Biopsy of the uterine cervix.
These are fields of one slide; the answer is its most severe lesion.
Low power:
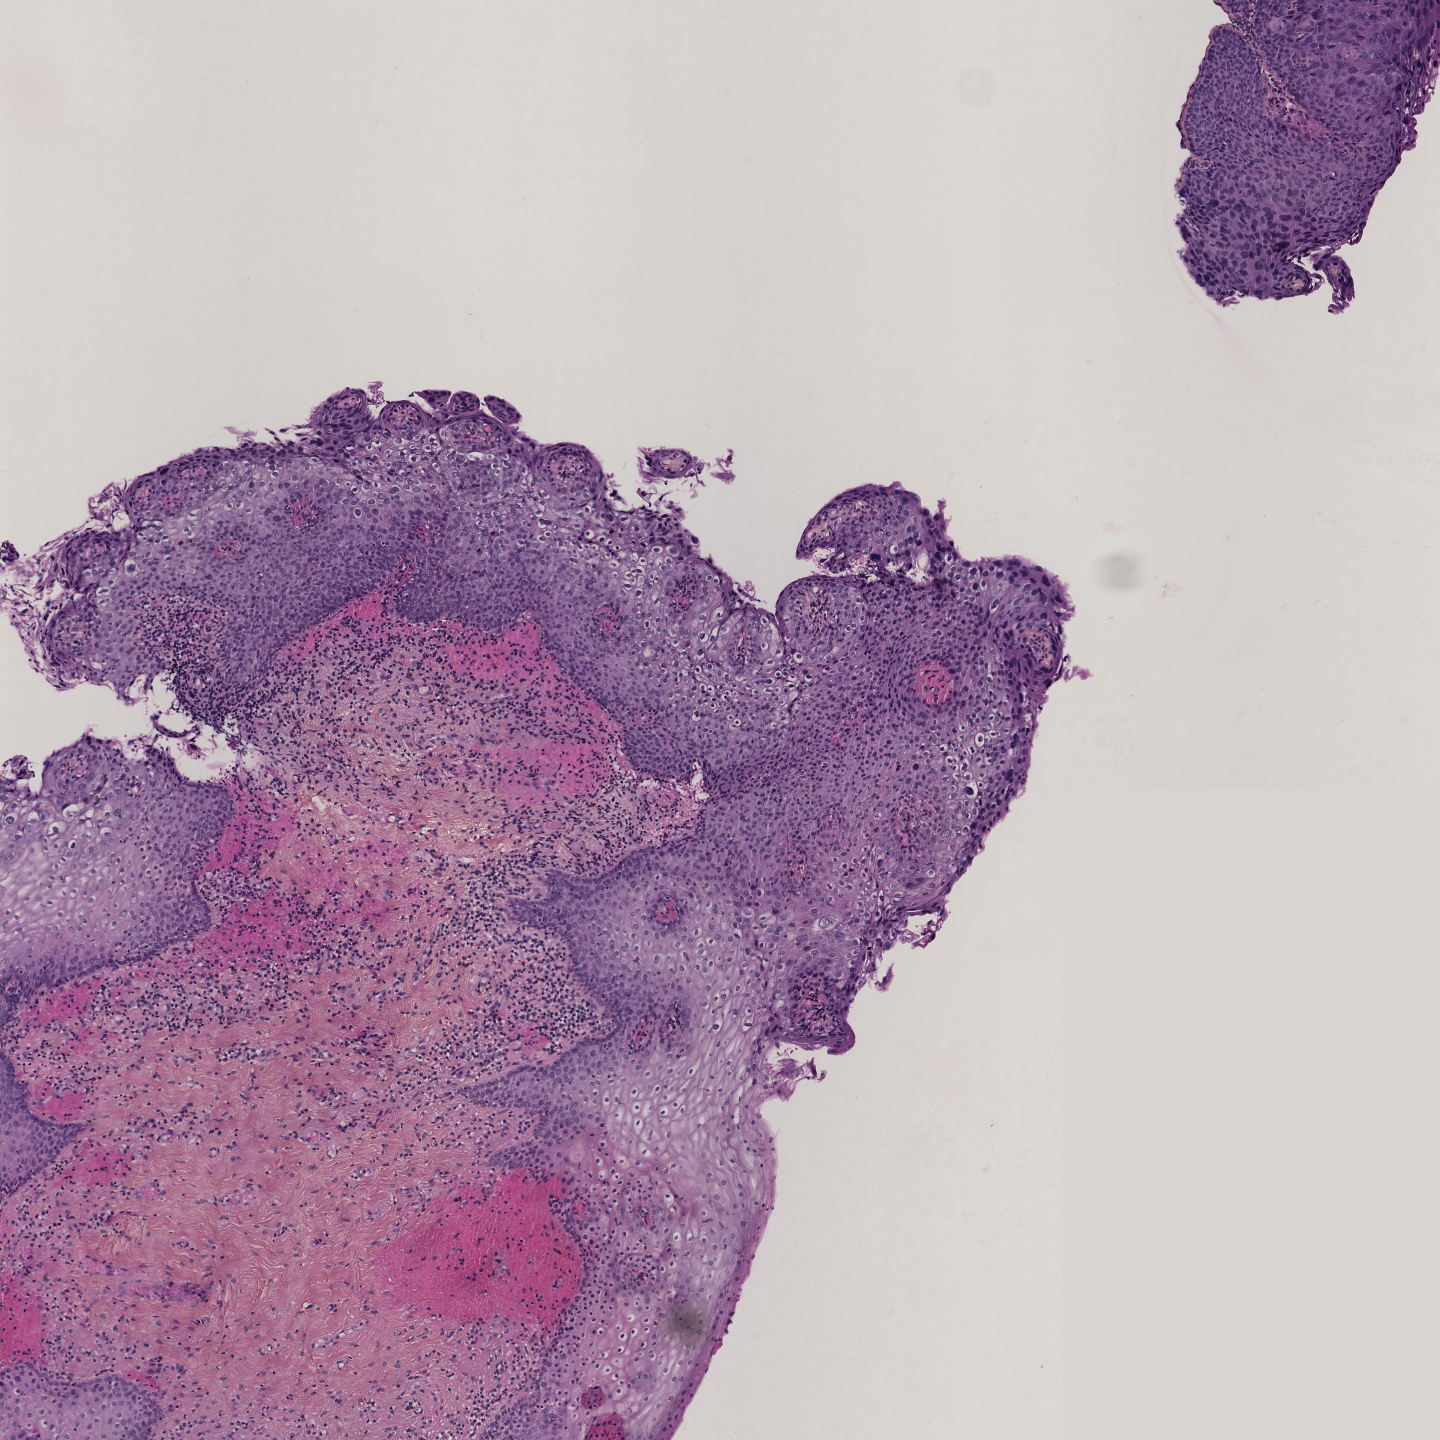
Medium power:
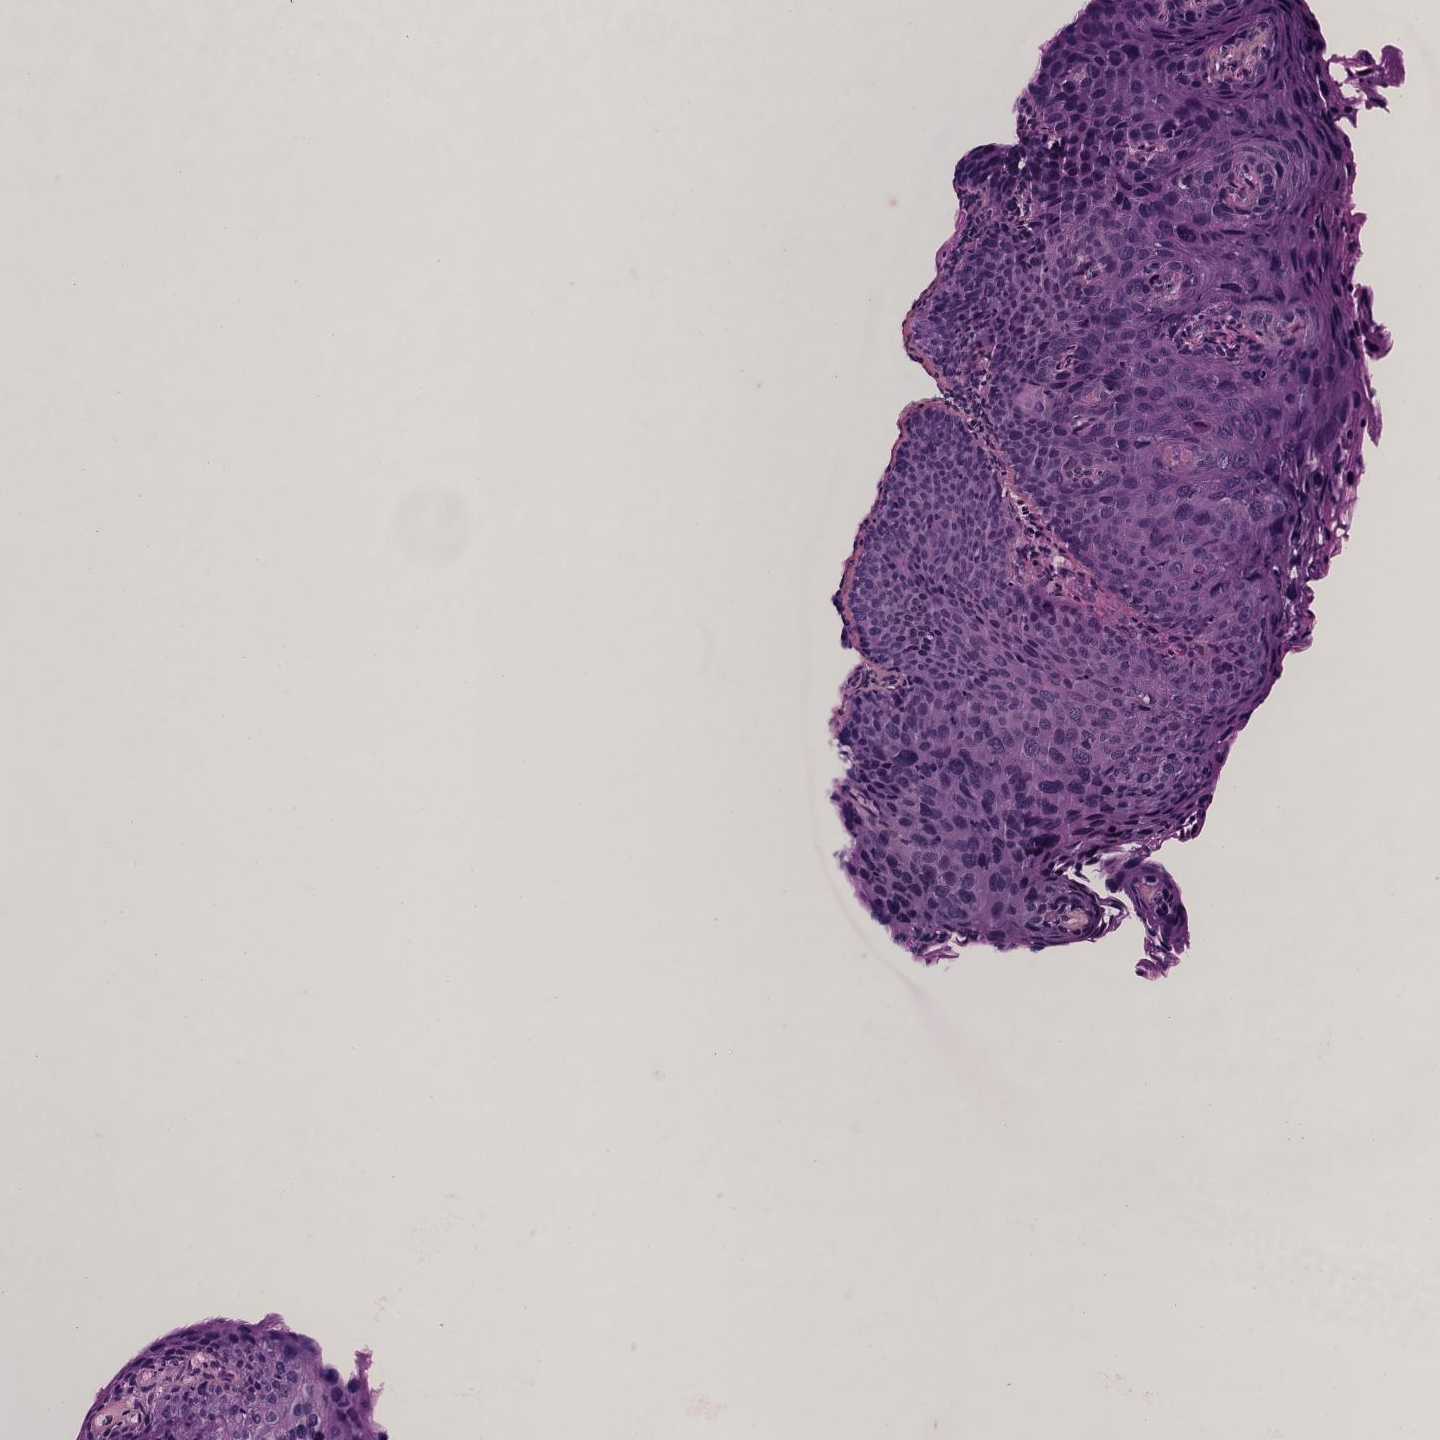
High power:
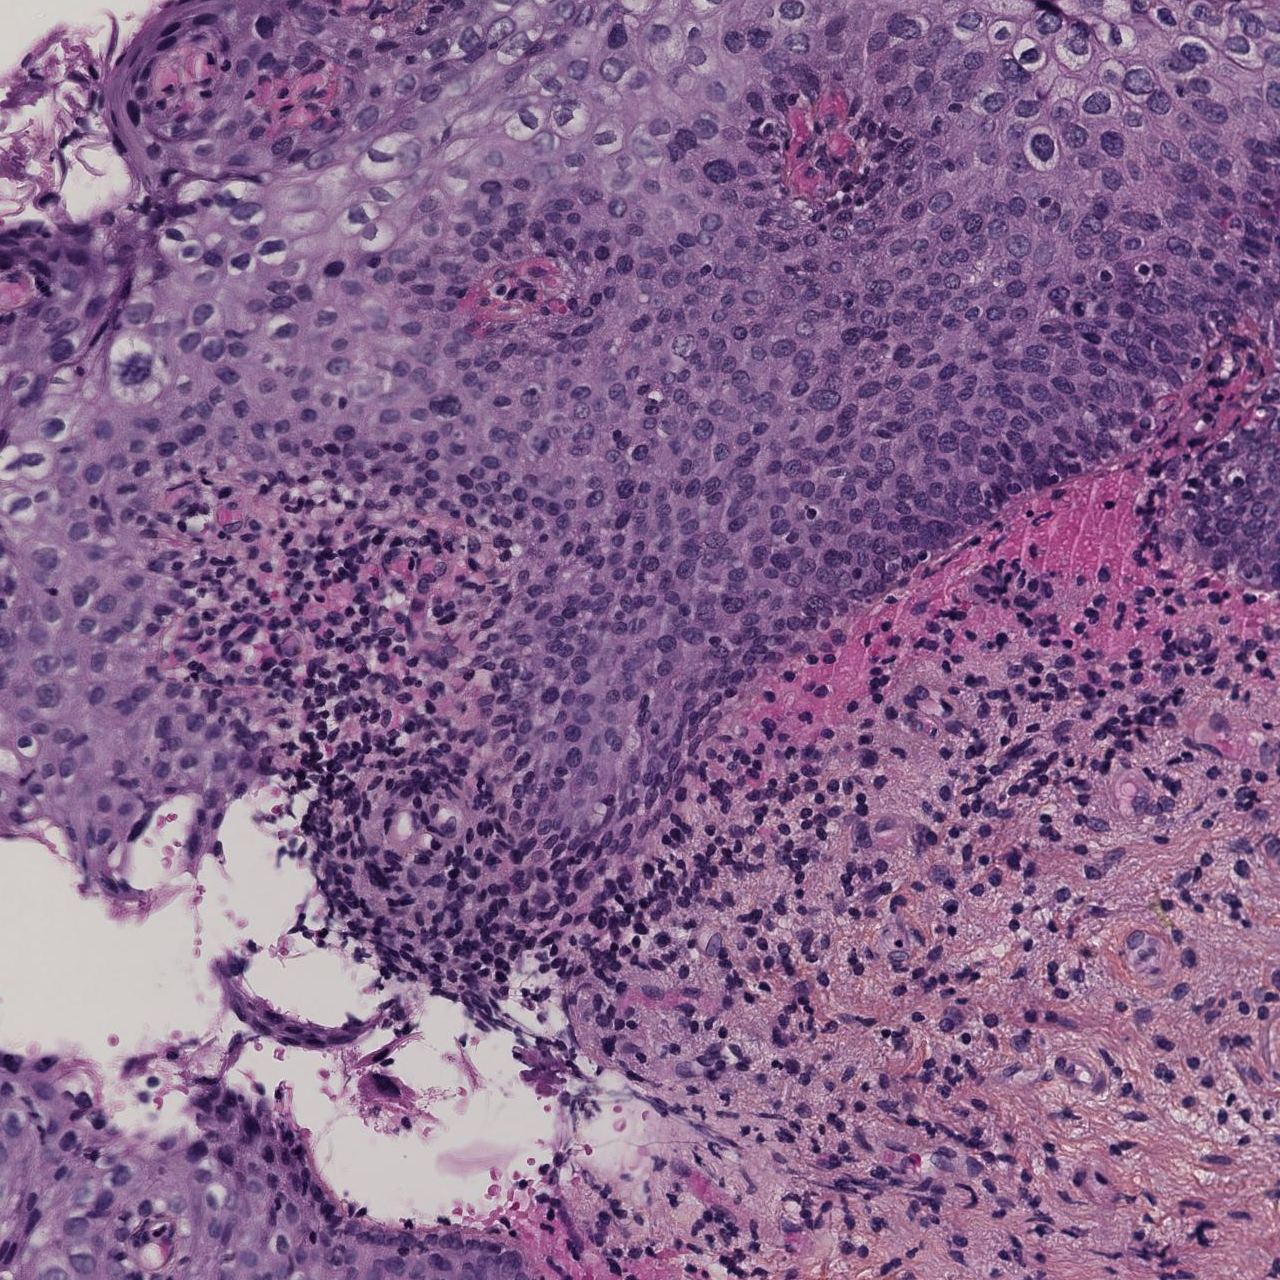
Most severe finding on the slide: high-grade squamous intraepithelial lesion.